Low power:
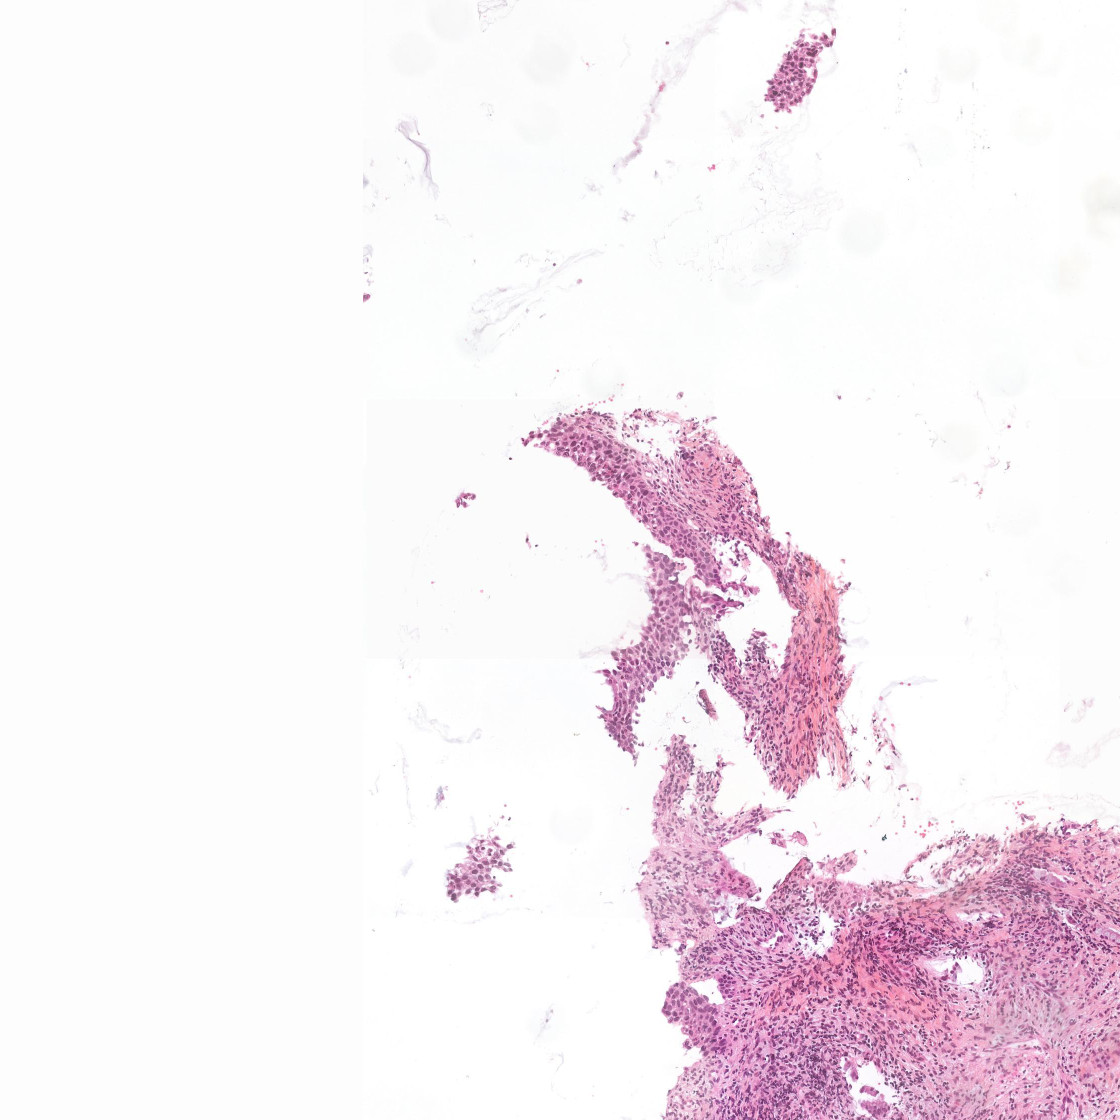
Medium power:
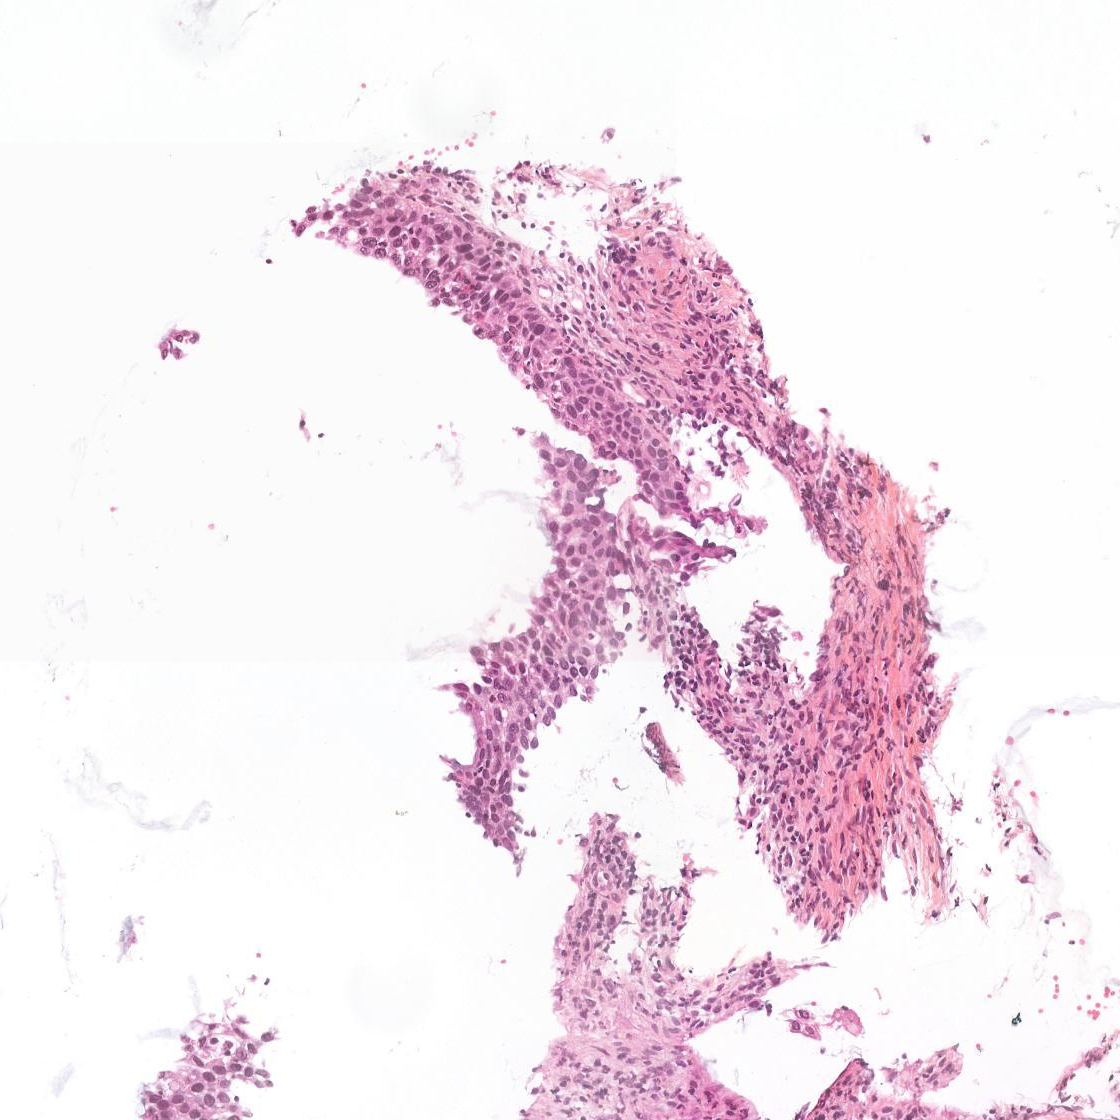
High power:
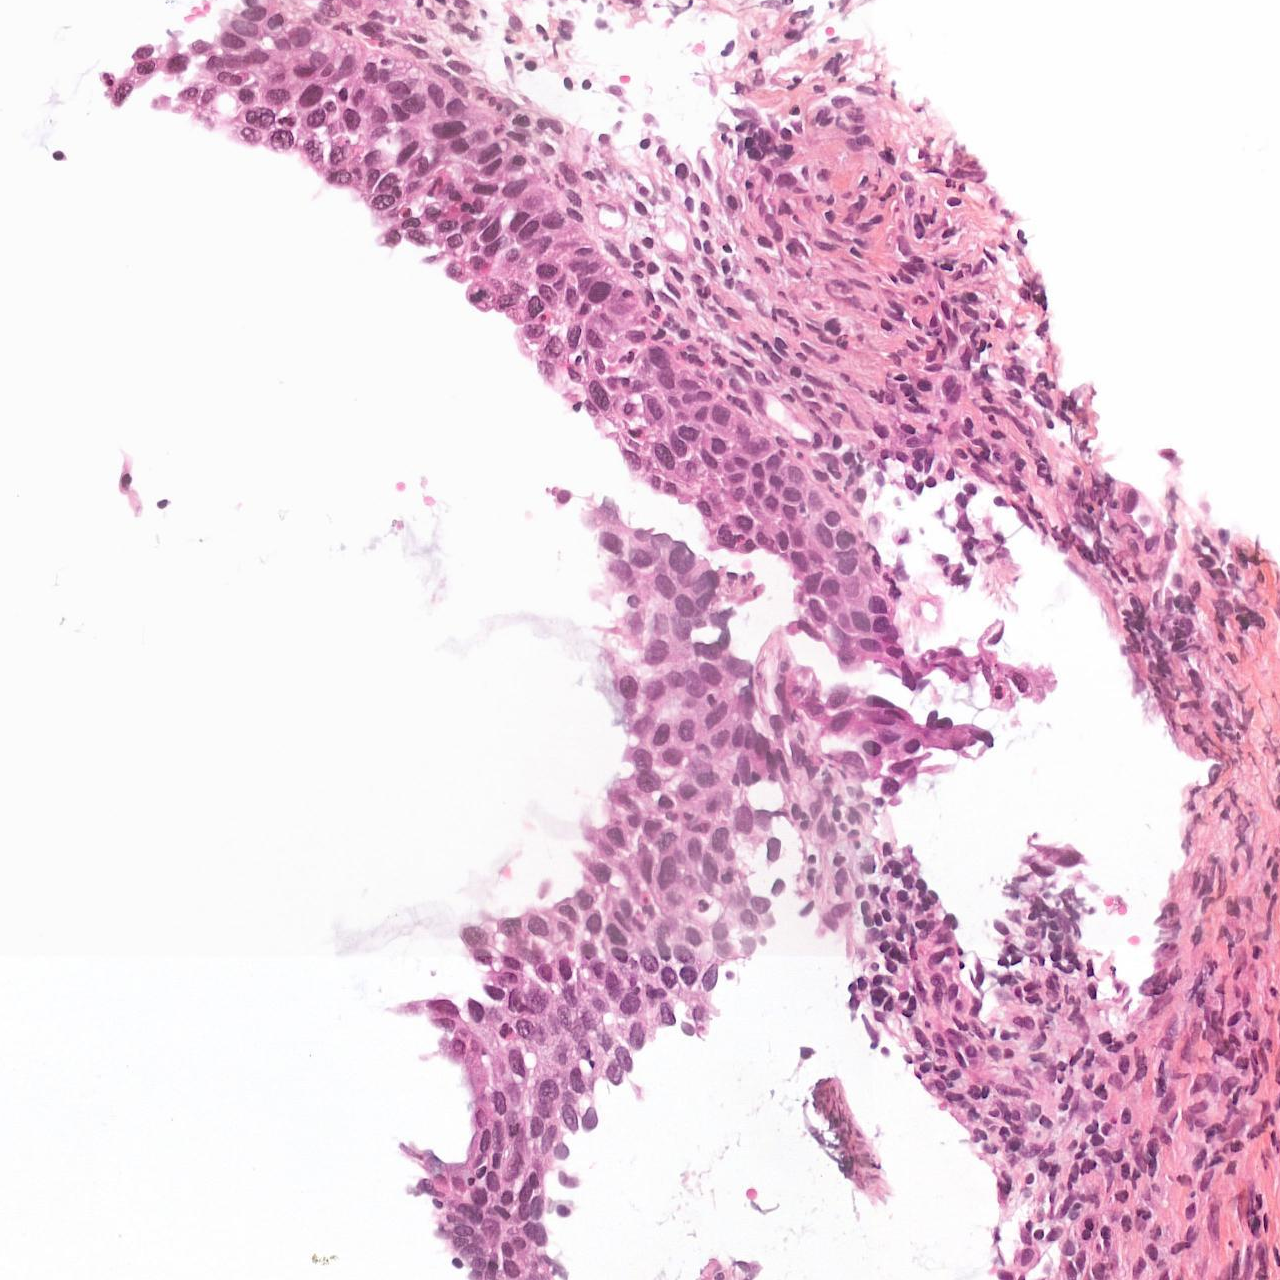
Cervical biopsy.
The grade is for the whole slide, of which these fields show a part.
Slide grade: high-grade squamous intraepithelial lesion.